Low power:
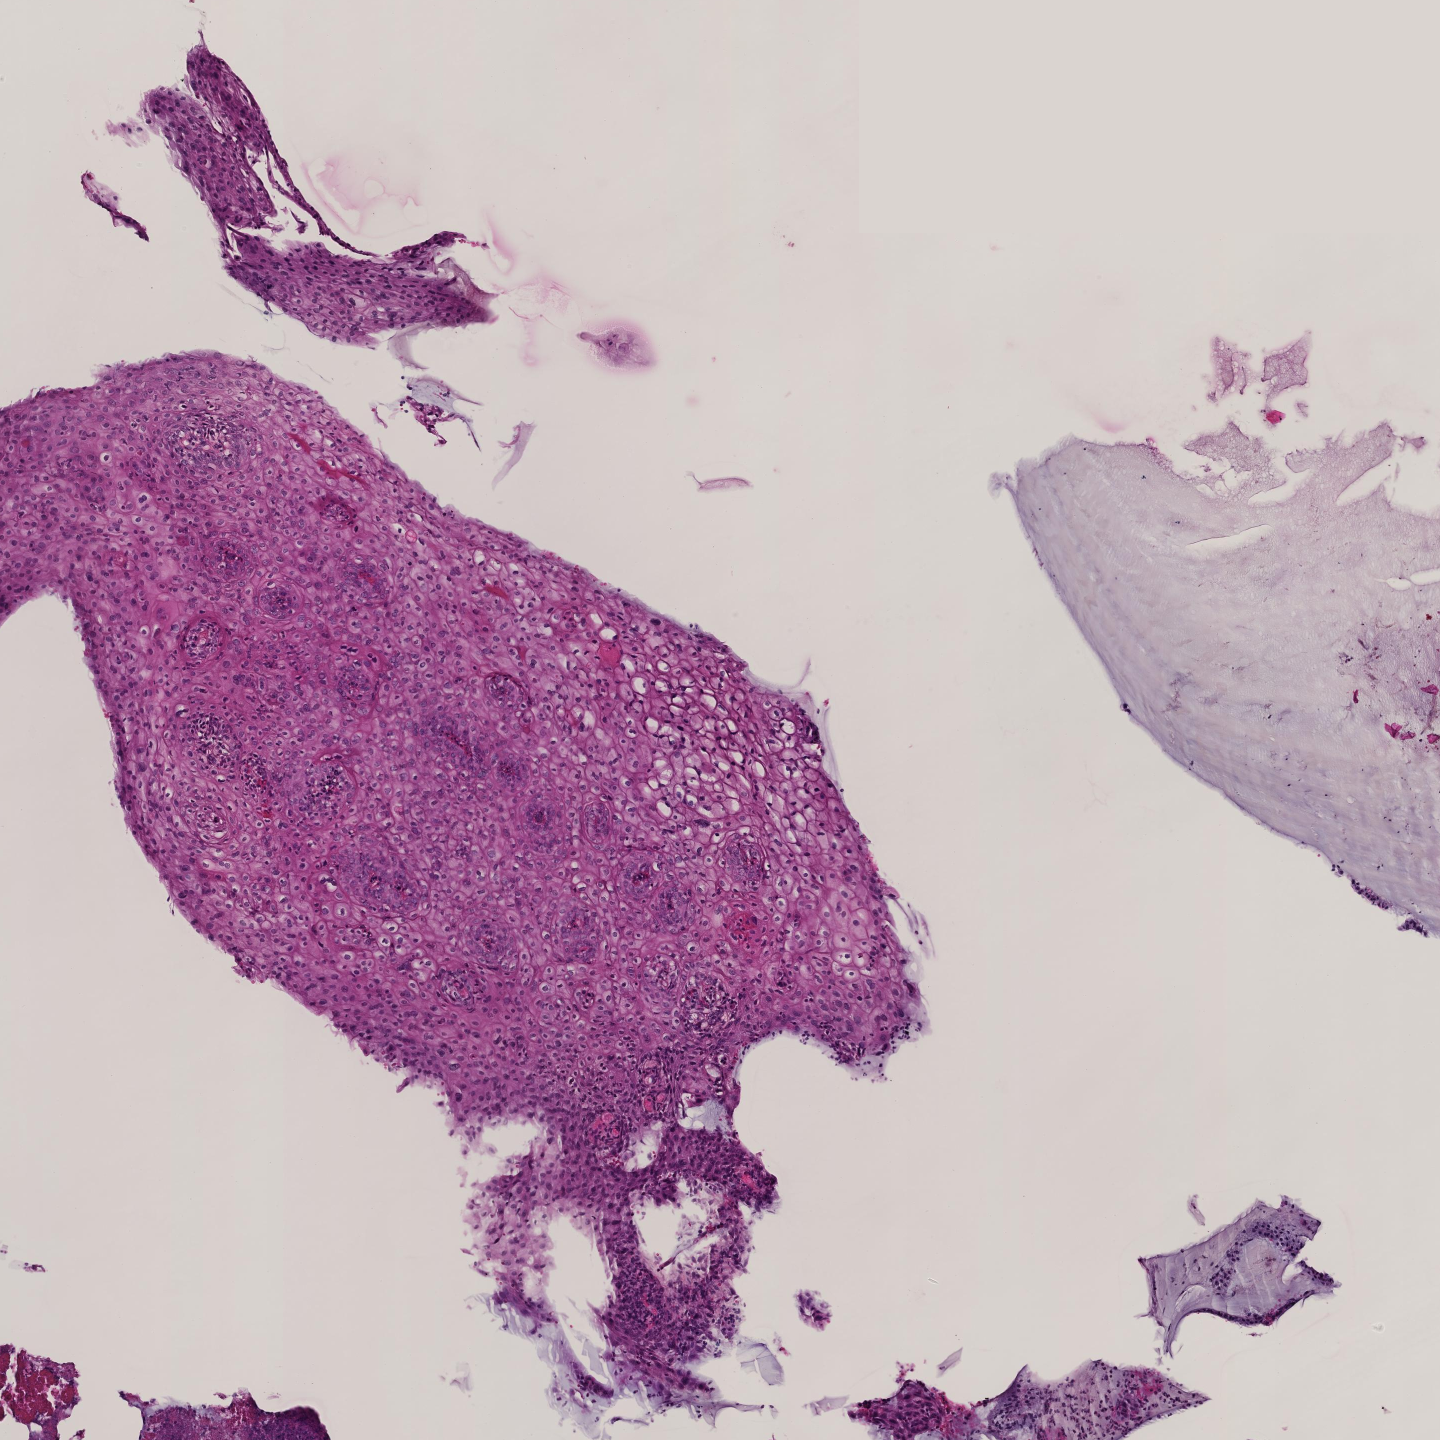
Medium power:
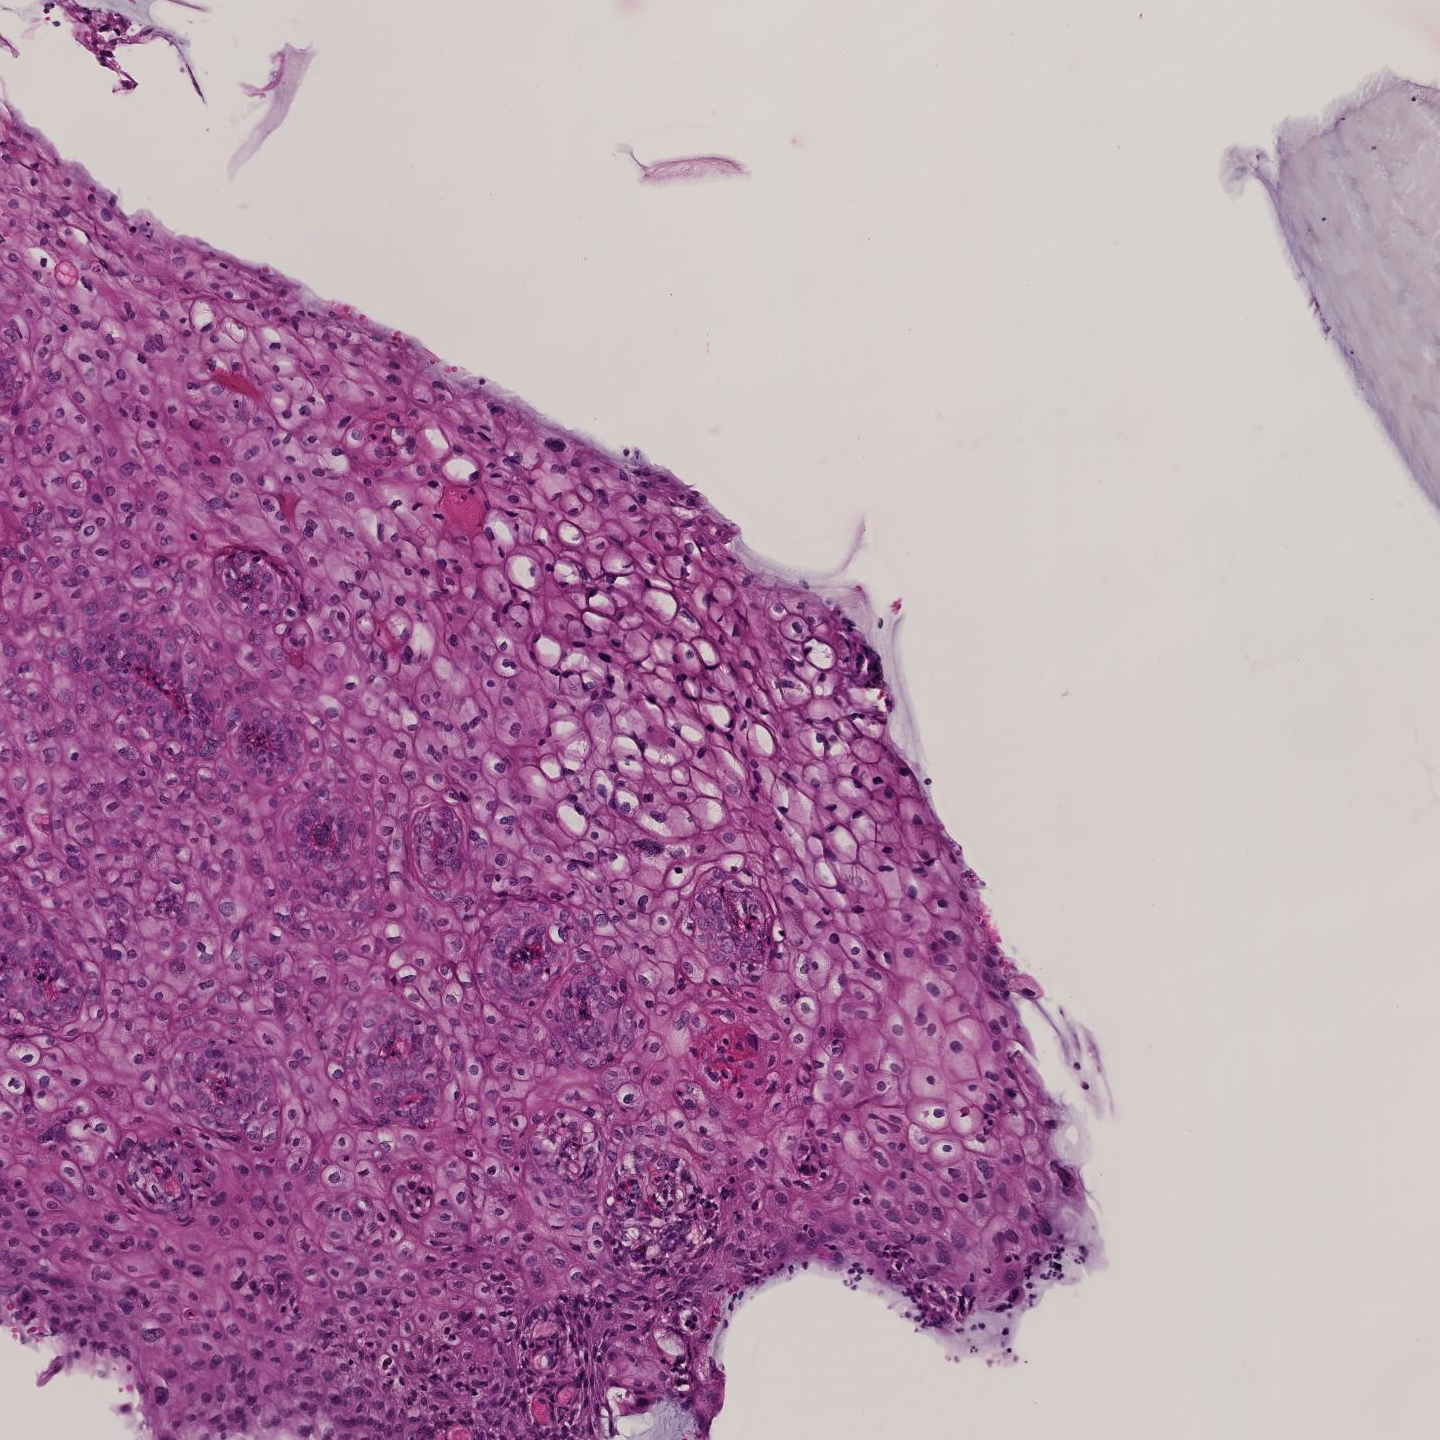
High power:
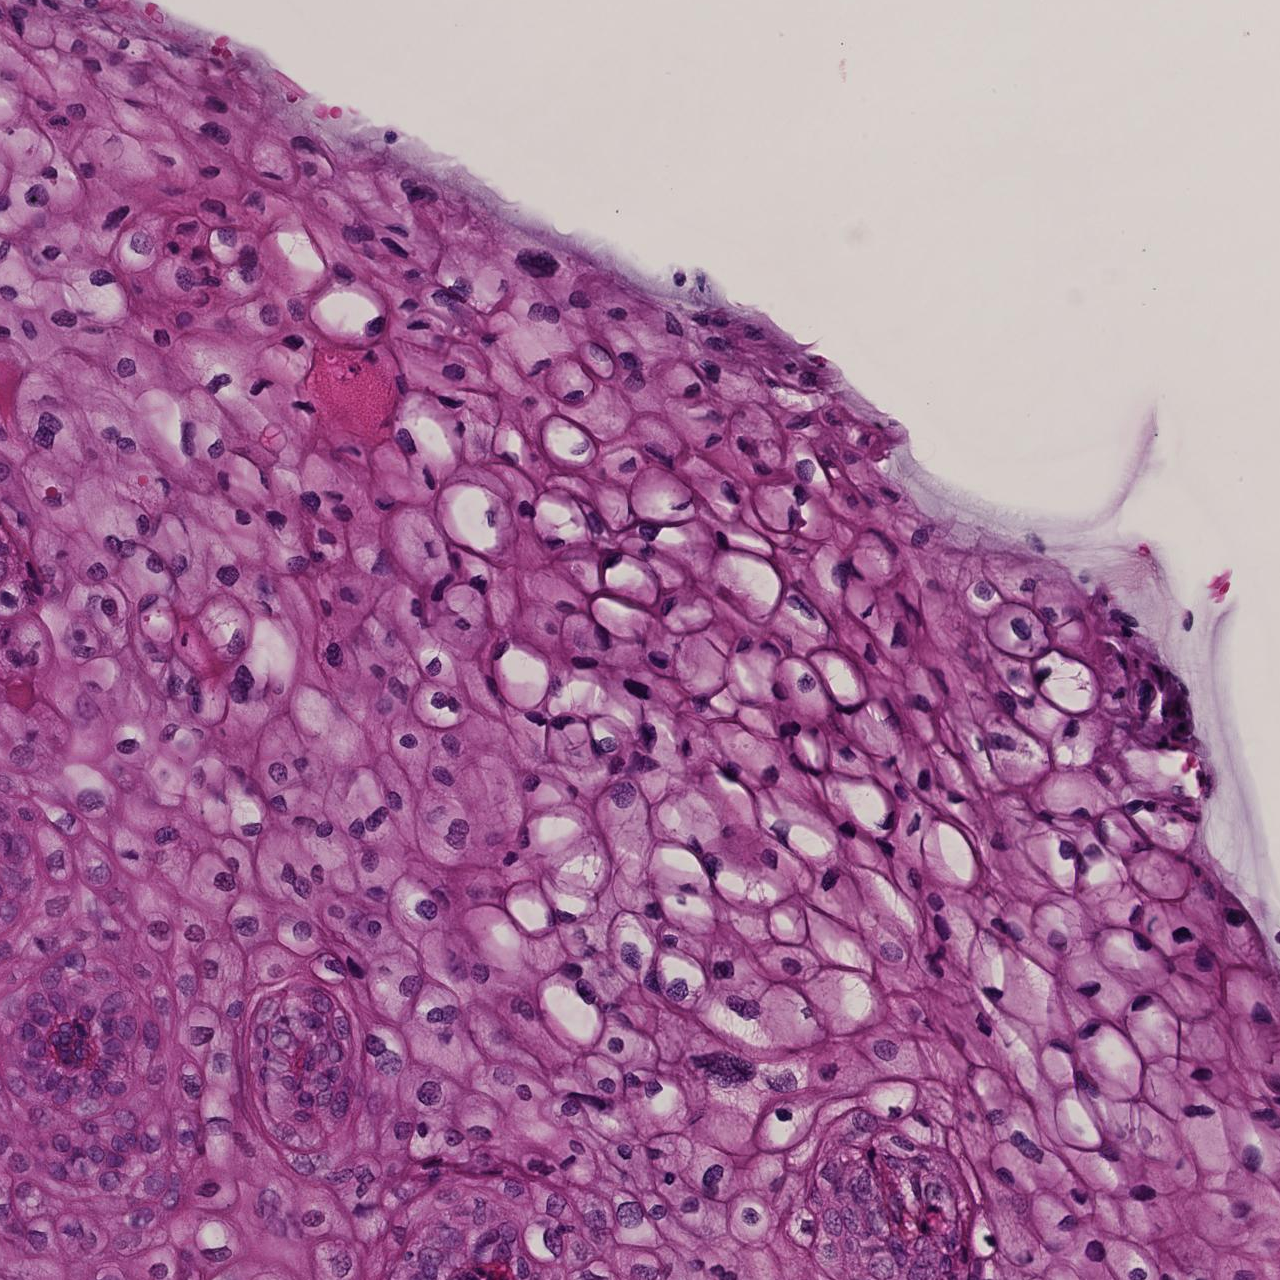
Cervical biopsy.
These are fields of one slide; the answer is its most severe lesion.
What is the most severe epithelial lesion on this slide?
Low-grade squamous intraepithelial lesion.